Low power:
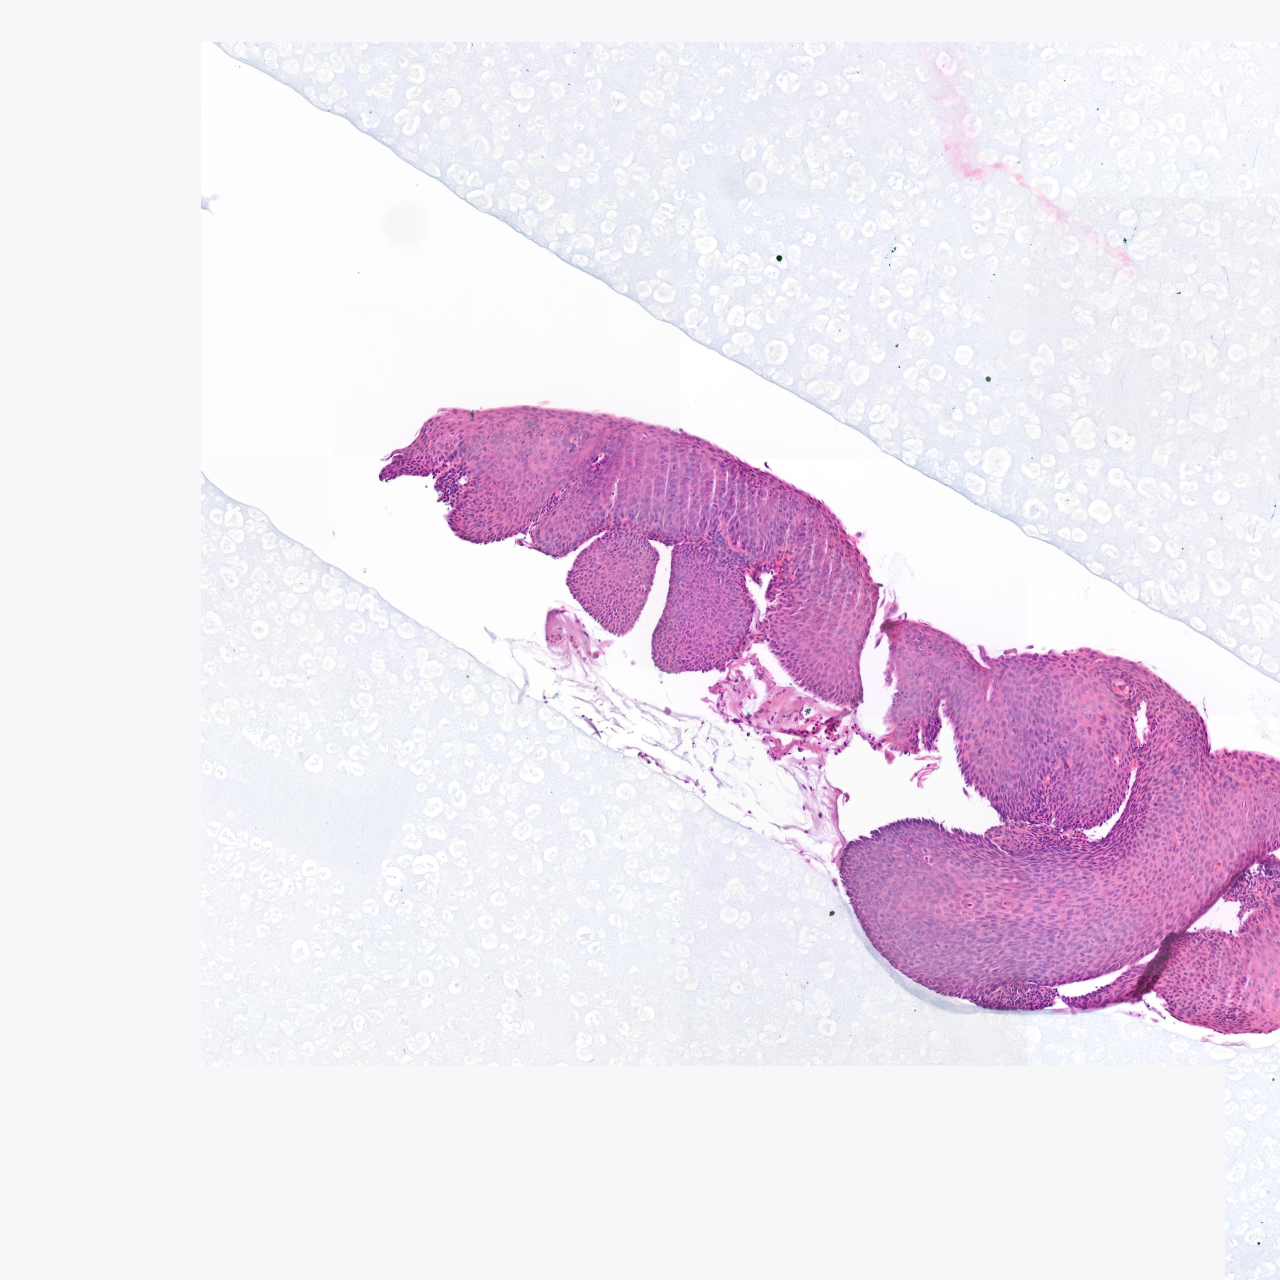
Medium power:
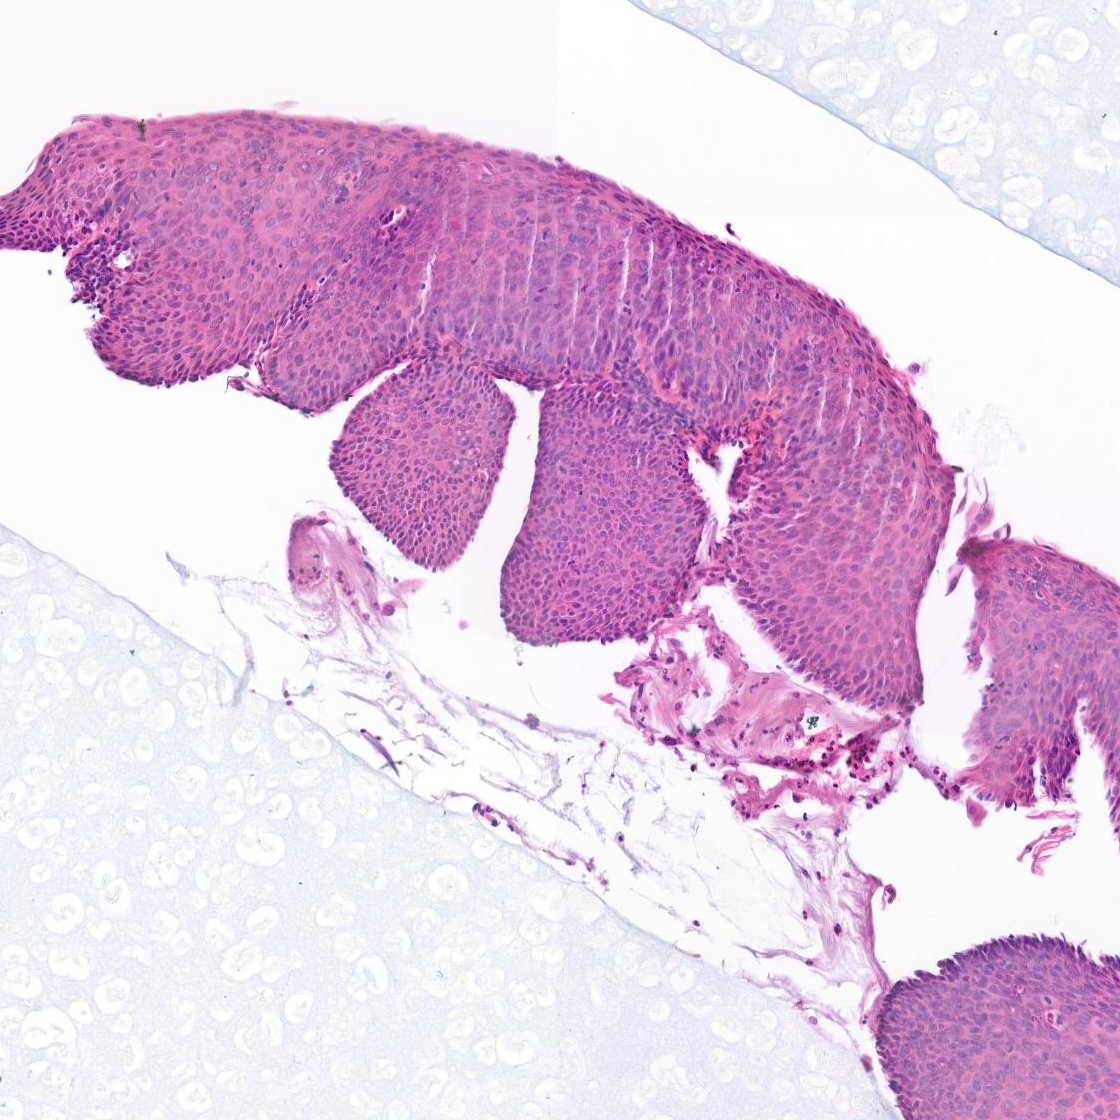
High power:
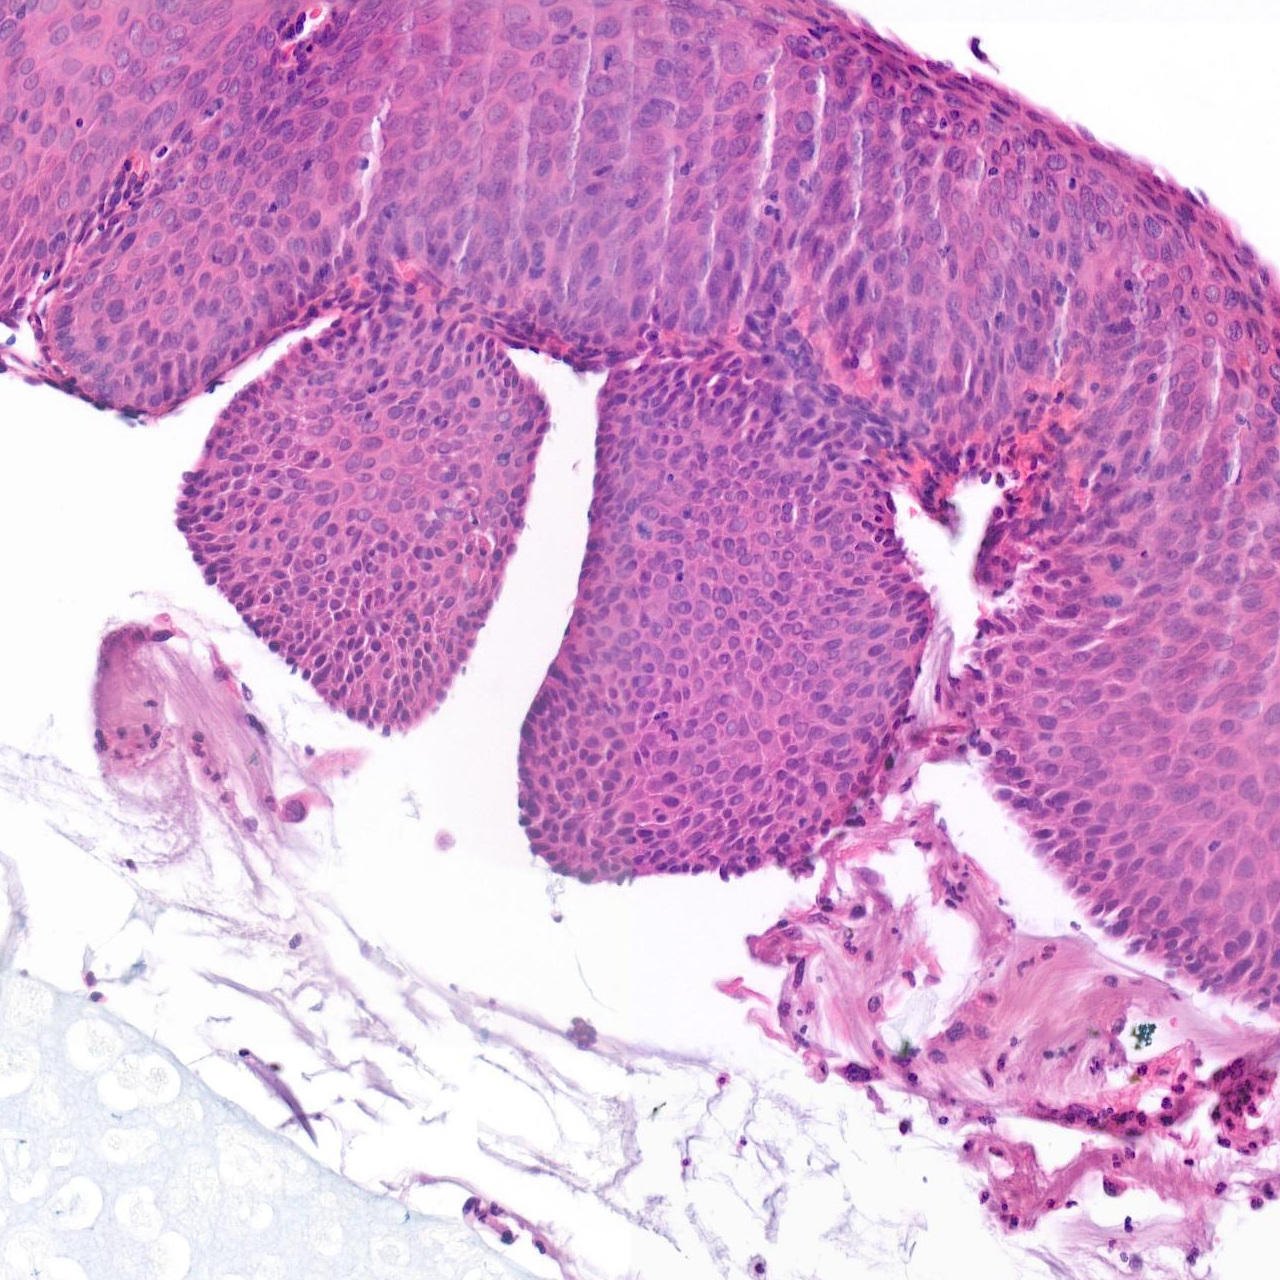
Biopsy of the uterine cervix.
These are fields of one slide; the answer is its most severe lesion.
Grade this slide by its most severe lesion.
High-grade squamous intraepithelial lesion.